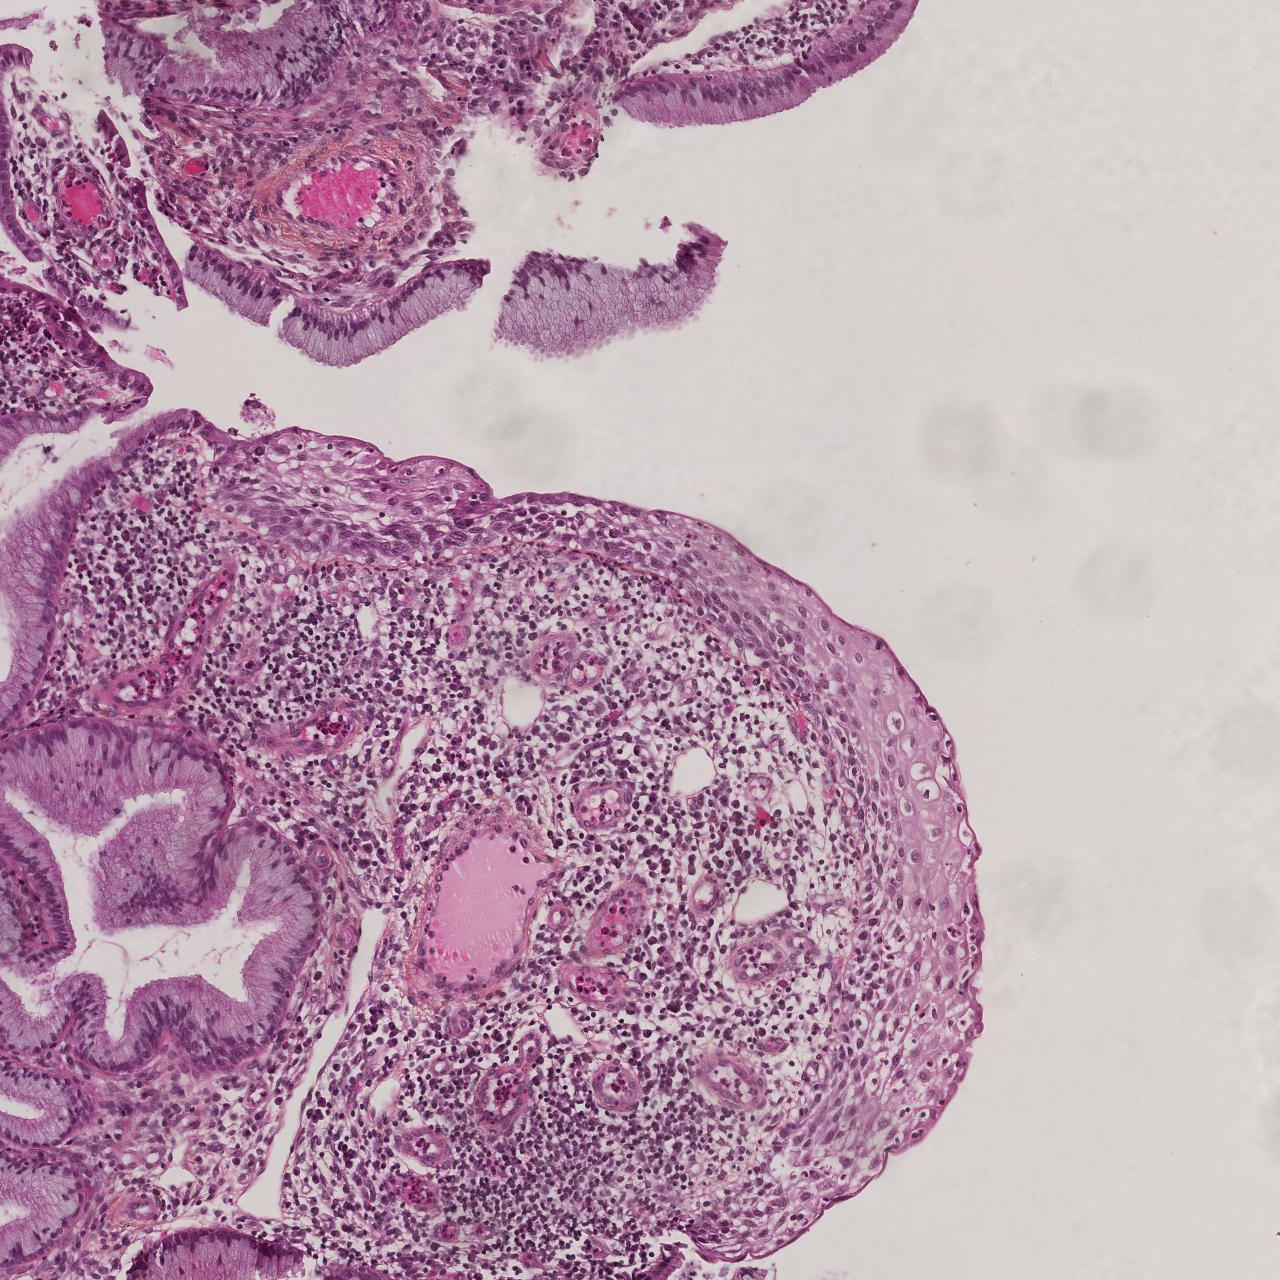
Cervical biopsy.
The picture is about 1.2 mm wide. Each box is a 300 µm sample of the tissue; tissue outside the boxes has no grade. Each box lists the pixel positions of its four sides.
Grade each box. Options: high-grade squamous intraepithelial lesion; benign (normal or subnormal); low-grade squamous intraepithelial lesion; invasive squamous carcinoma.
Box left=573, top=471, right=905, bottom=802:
Benign (normal or subnormal).
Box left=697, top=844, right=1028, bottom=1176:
Benign (normal or subnormal).